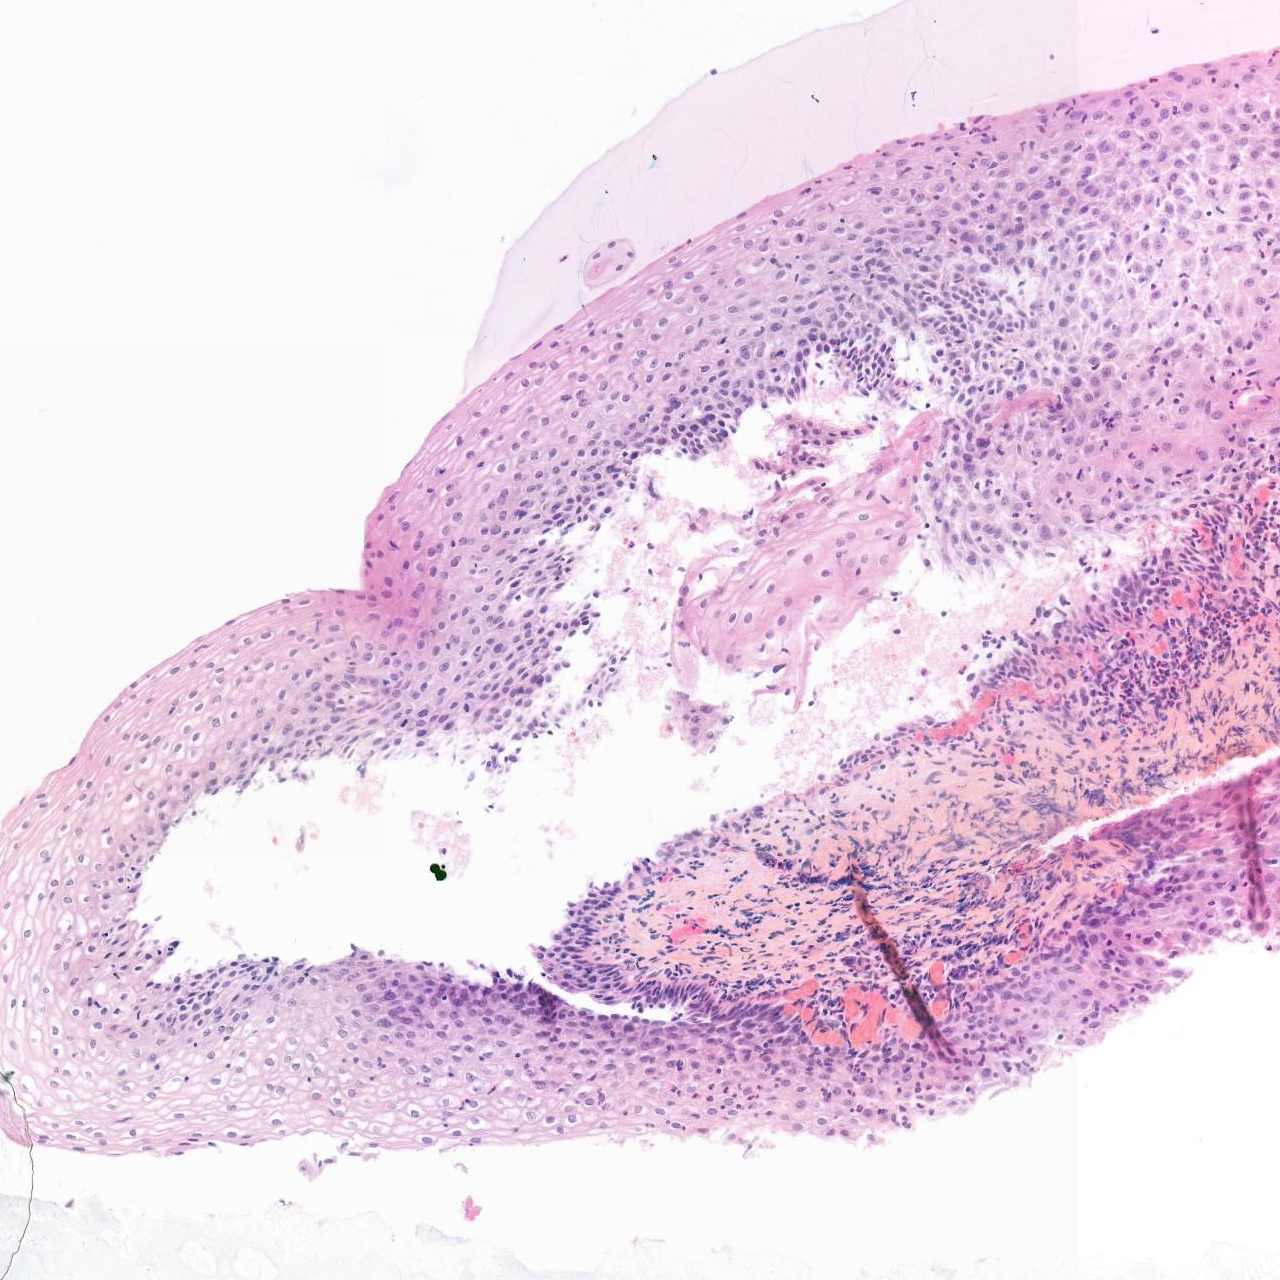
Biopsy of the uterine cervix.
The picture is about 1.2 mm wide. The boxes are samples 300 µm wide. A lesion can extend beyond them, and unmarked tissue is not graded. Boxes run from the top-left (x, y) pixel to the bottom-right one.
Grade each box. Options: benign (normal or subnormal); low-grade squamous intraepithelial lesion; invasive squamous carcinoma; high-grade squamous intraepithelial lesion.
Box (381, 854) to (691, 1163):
Benign (normal or subnormal).
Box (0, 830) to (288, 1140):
Benign (normal or subnormal).
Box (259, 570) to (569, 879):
Benign (normal or subnormal).
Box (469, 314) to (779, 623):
Benign (normal or subnormal).
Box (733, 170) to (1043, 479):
Benign (normal or subnormal).